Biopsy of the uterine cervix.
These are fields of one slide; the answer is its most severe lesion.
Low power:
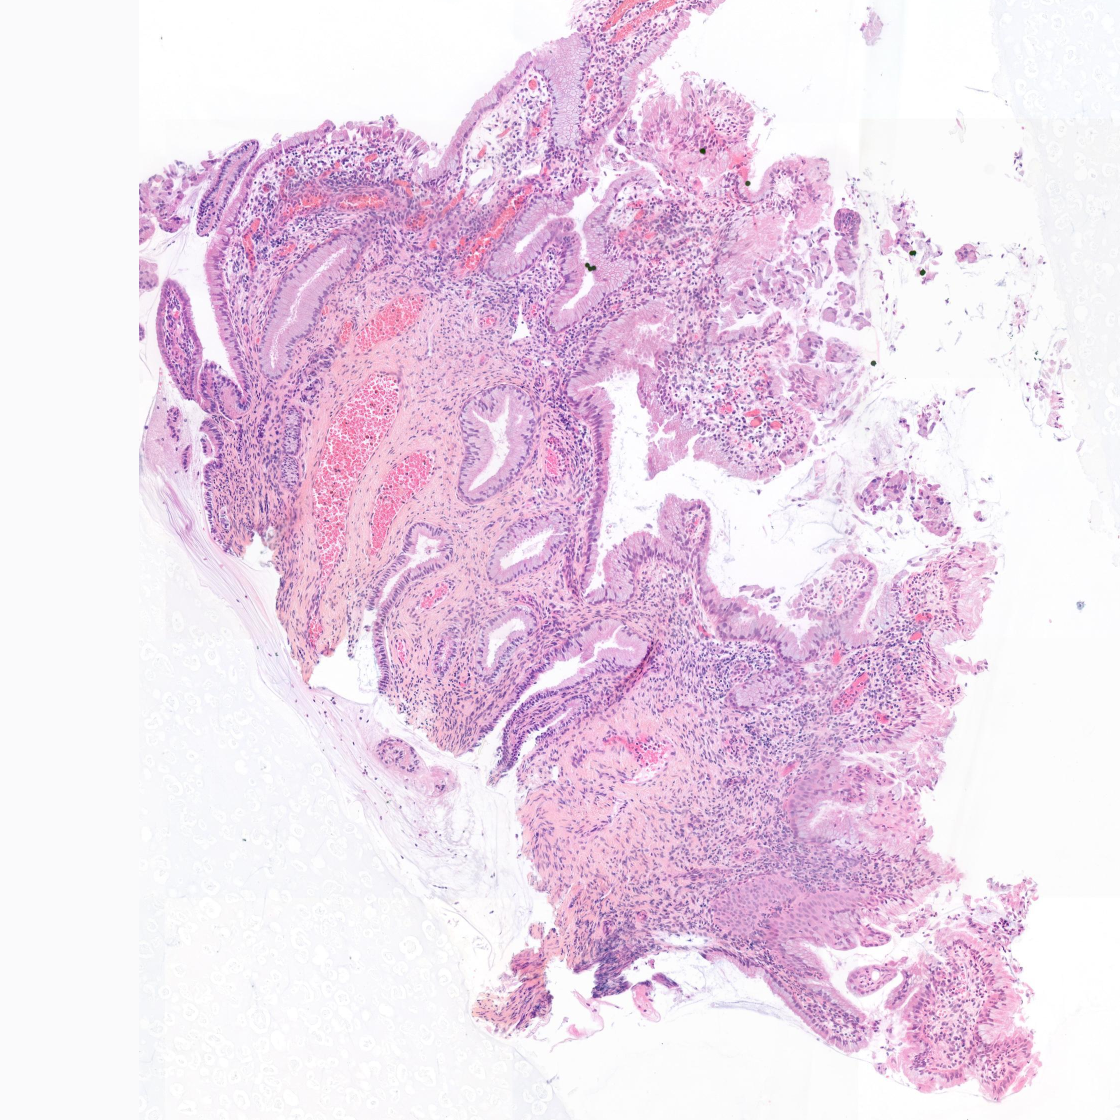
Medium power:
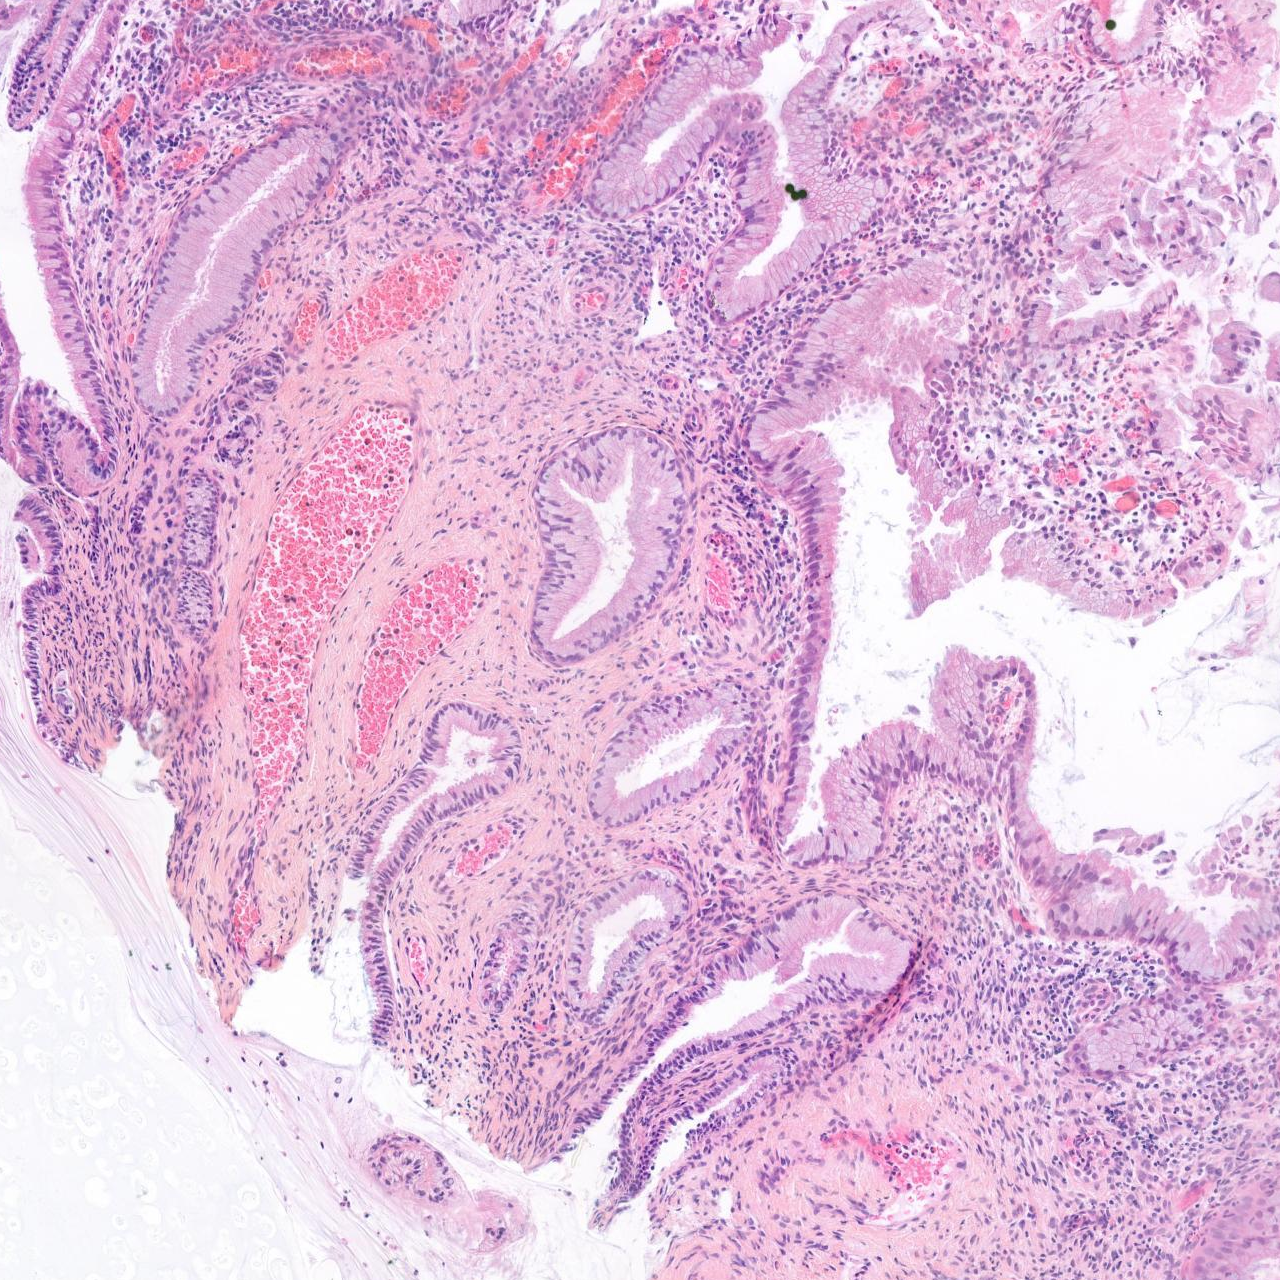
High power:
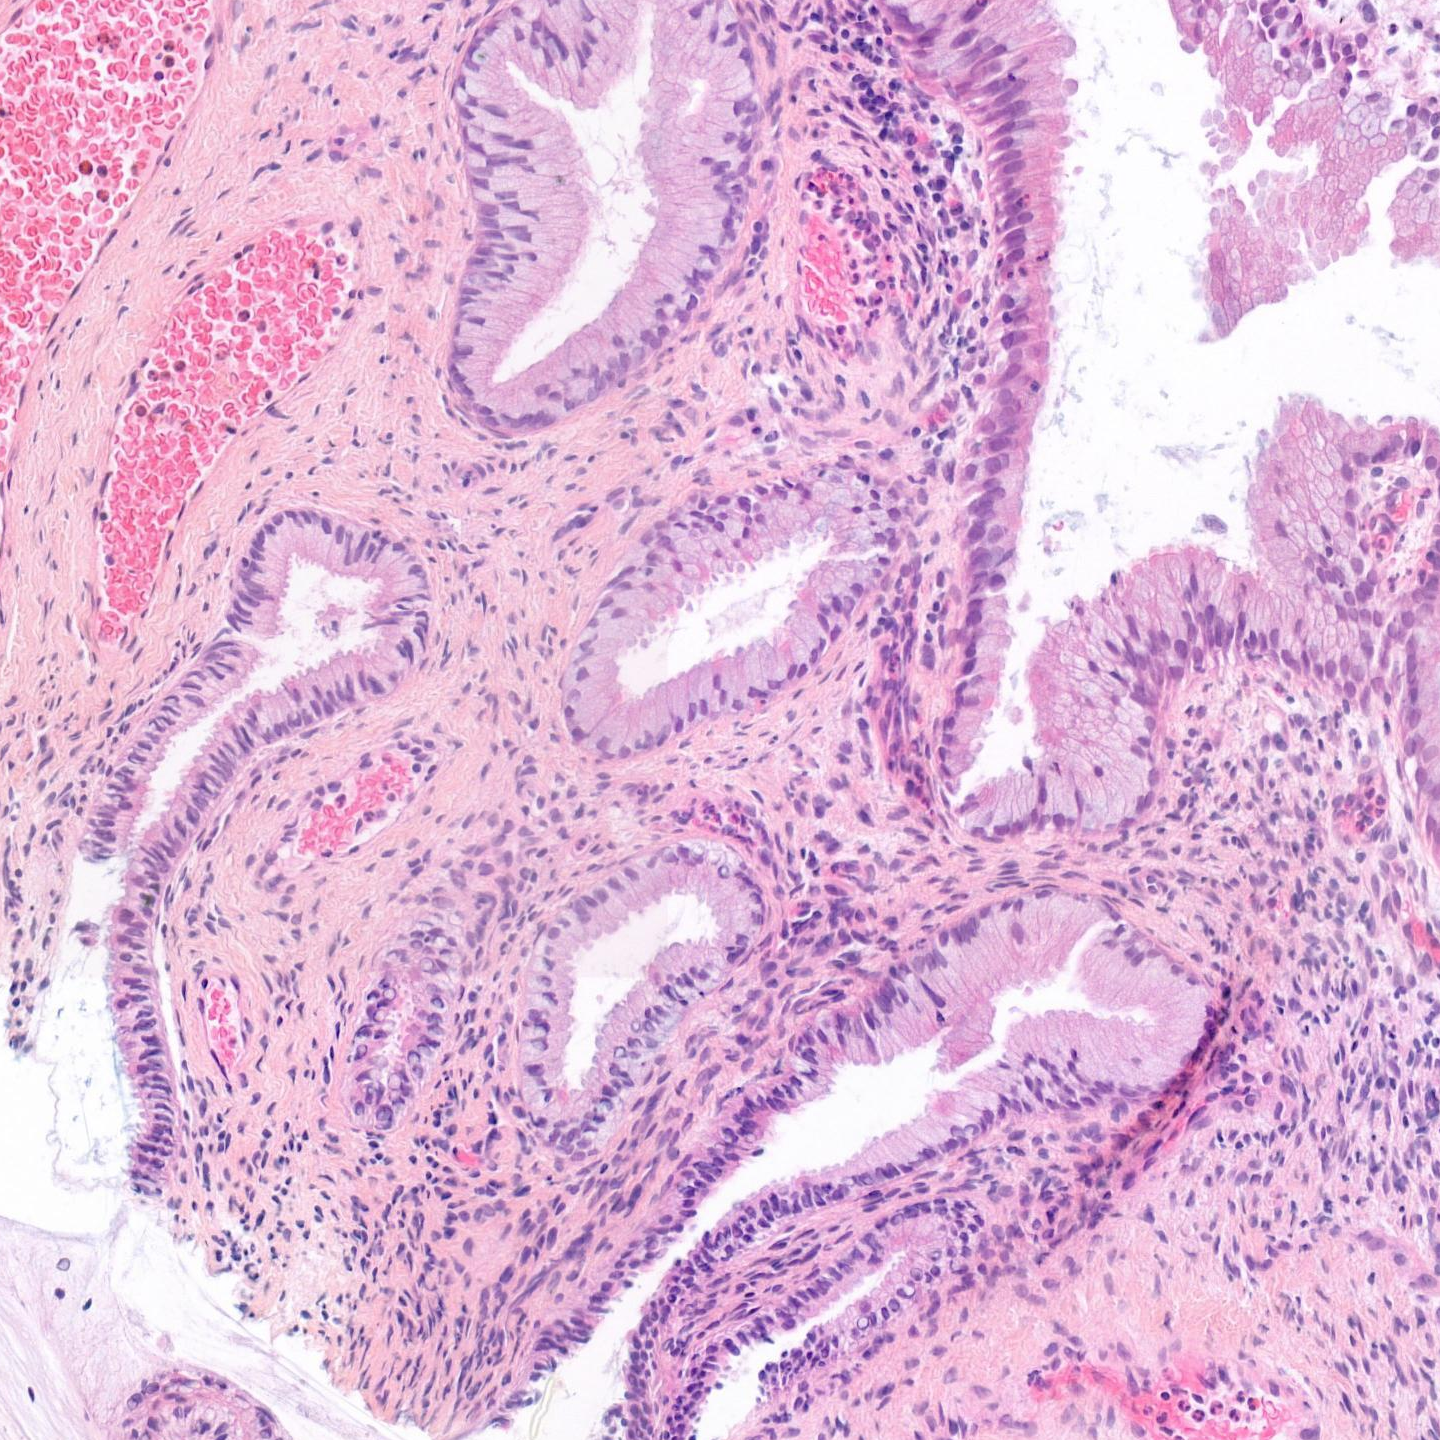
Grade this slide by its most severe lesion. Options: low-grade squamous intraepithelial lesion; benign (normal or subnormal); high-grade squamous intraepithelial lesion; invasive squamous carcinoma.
Benign (normal or subnormal).